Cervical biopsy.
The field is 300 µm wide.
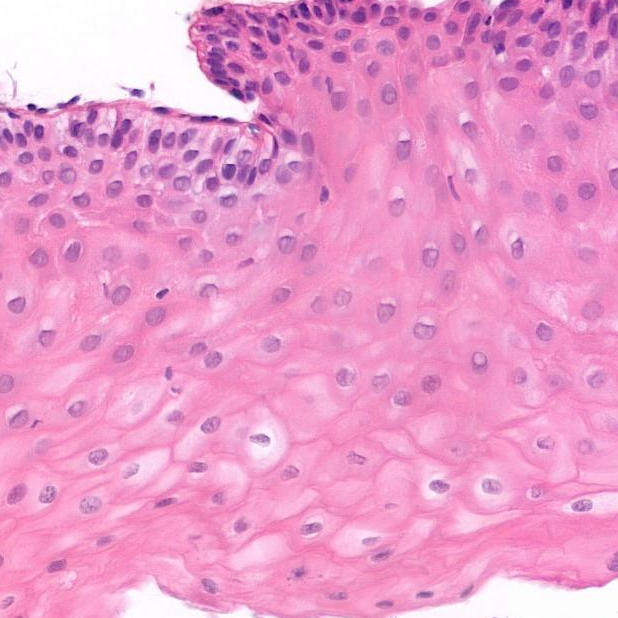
Benign (normal or subnormal).